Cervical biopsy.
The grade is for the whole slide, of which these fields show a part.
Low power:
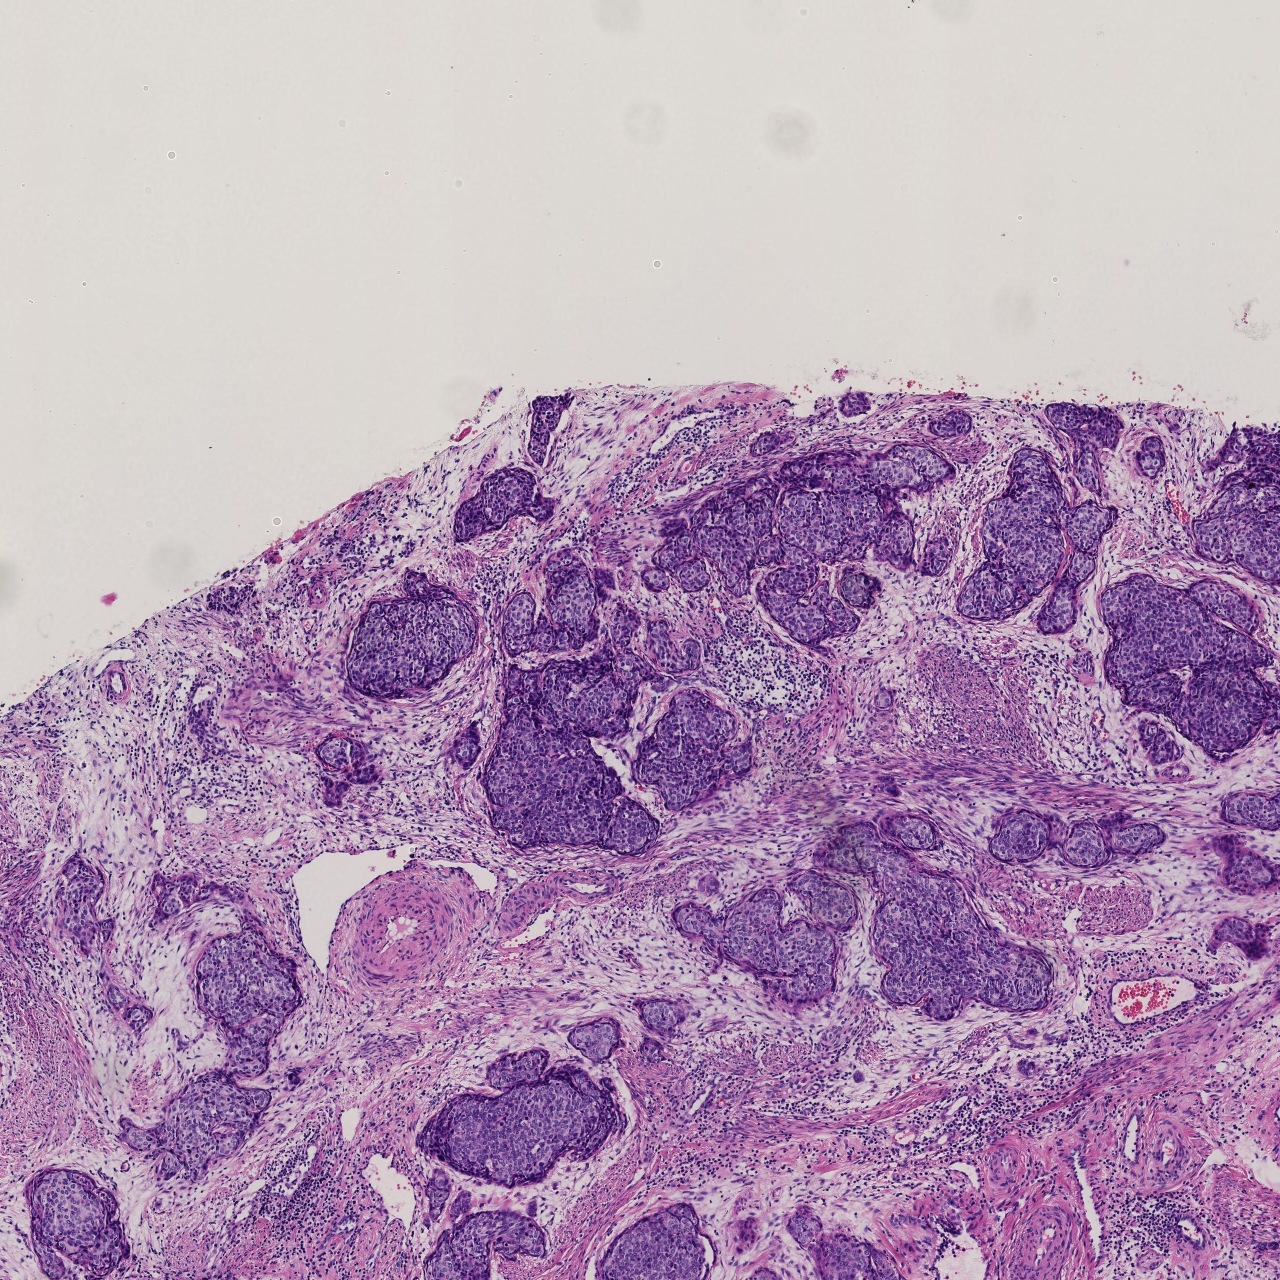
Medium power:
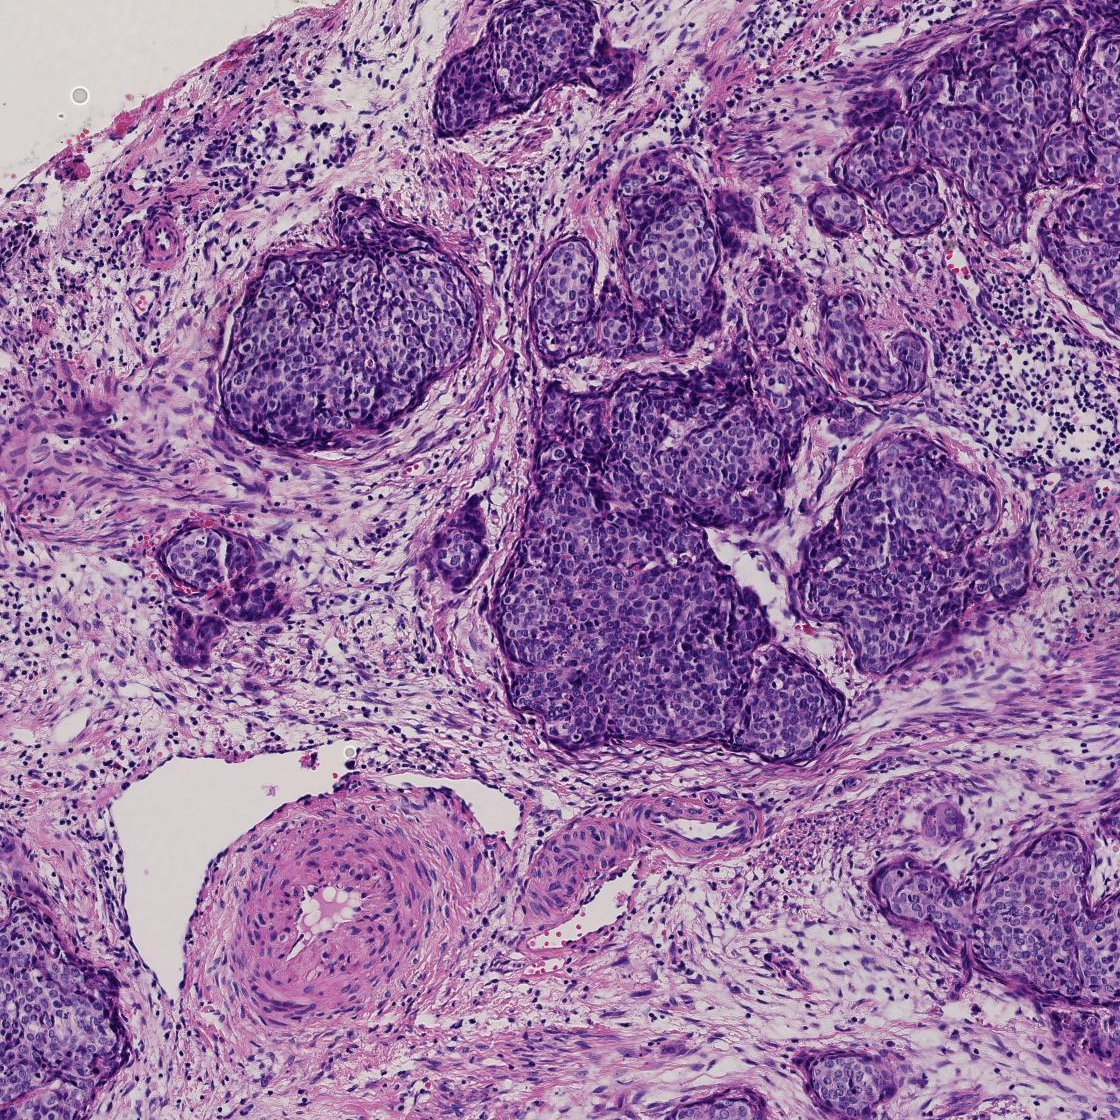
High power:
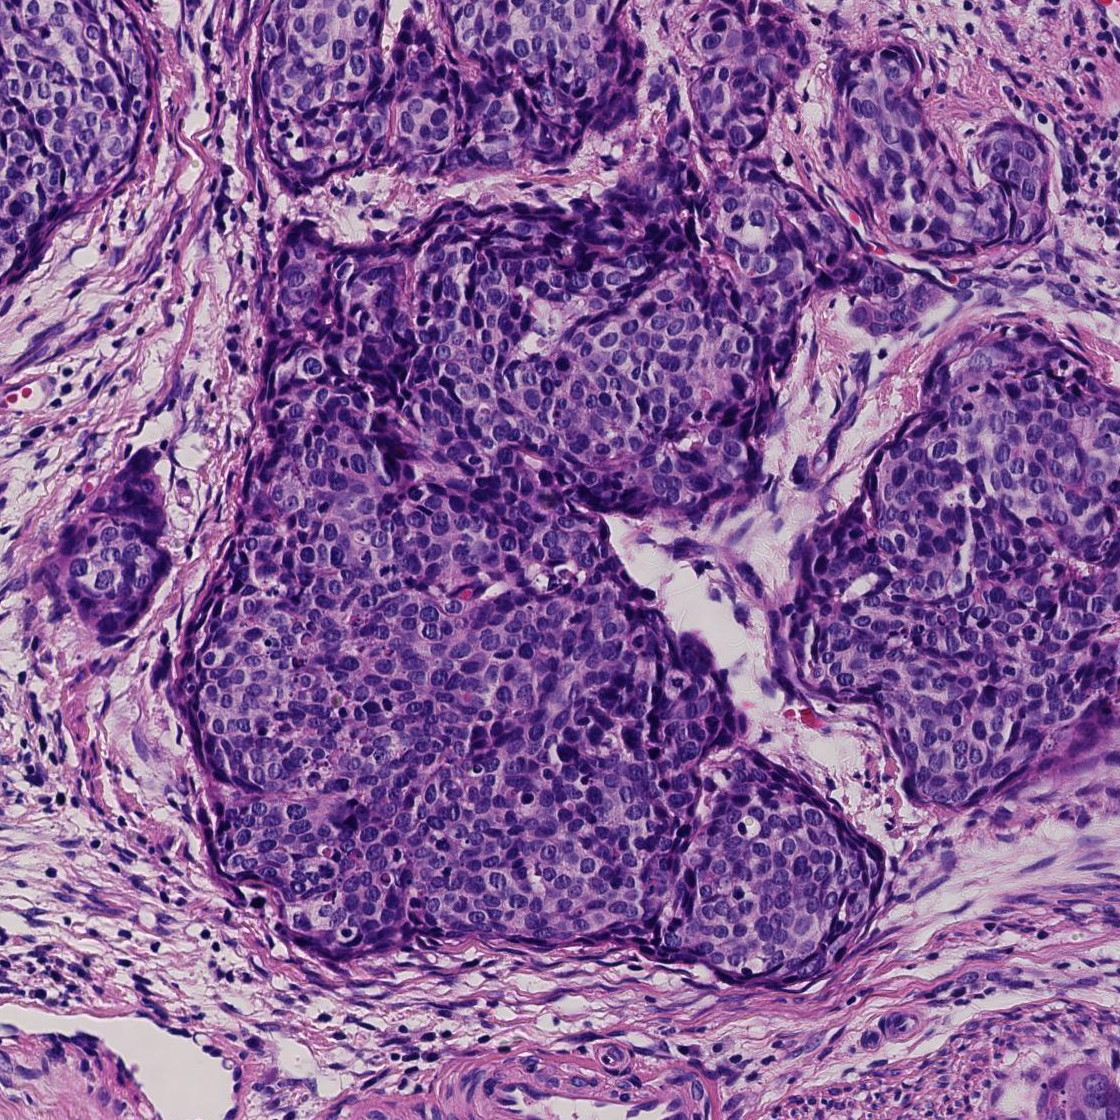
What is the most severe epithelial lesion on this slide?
Most severe finding on the slide: invasive cancer (squamous carcinoma).